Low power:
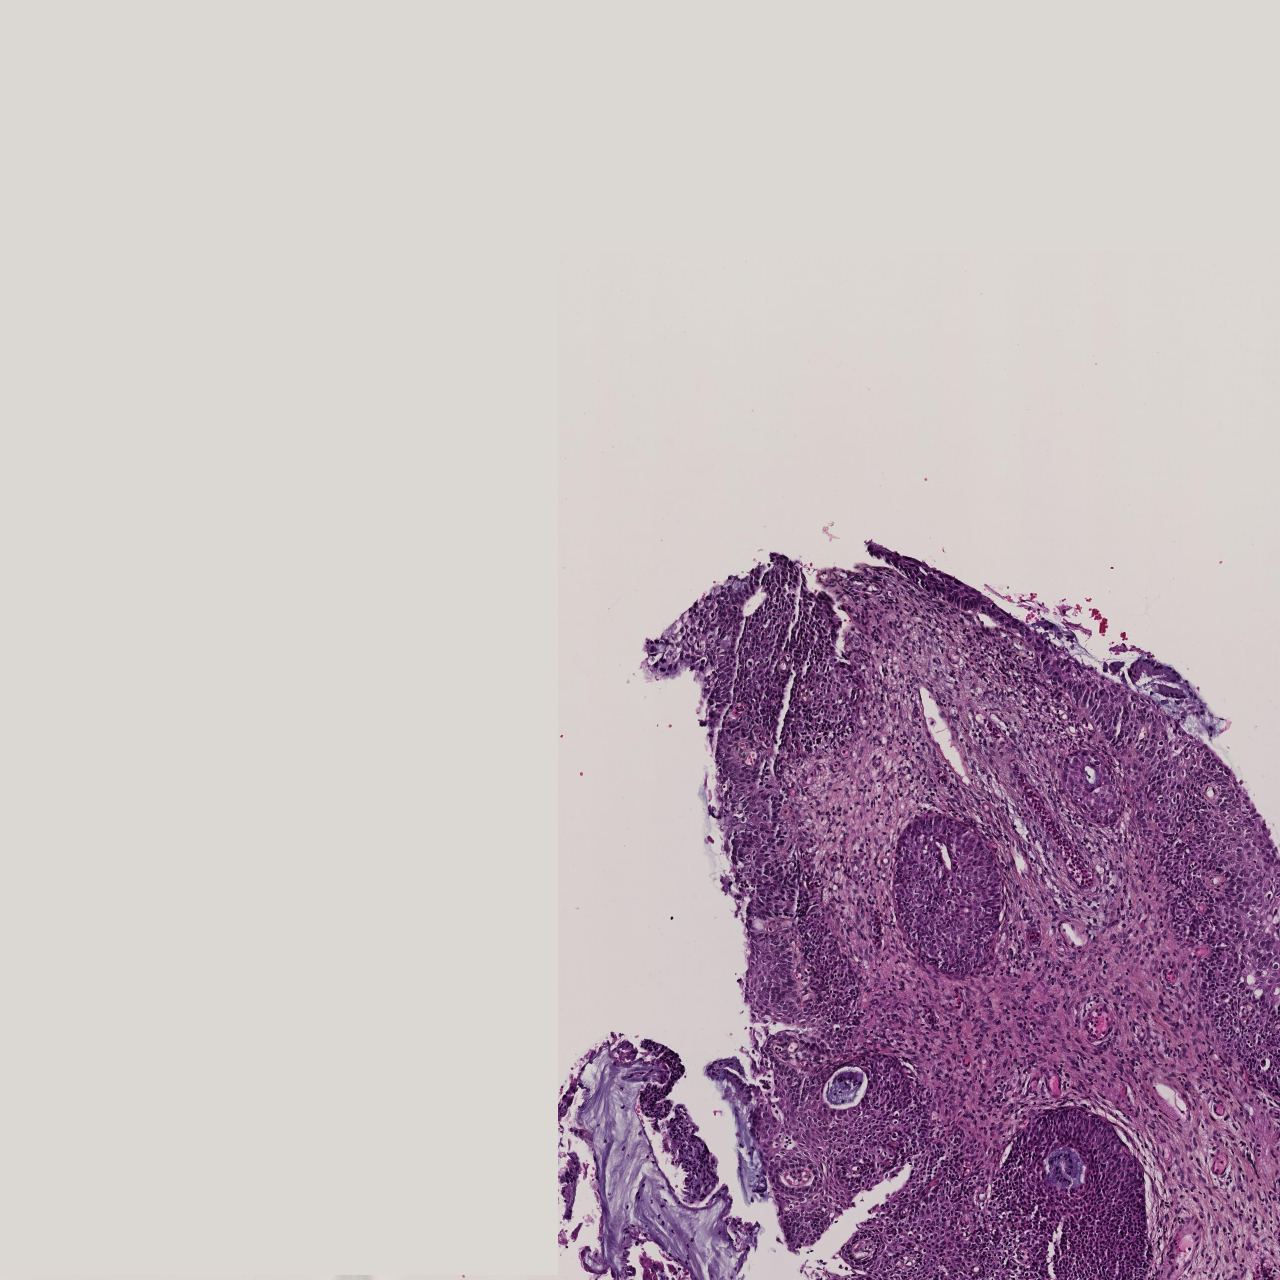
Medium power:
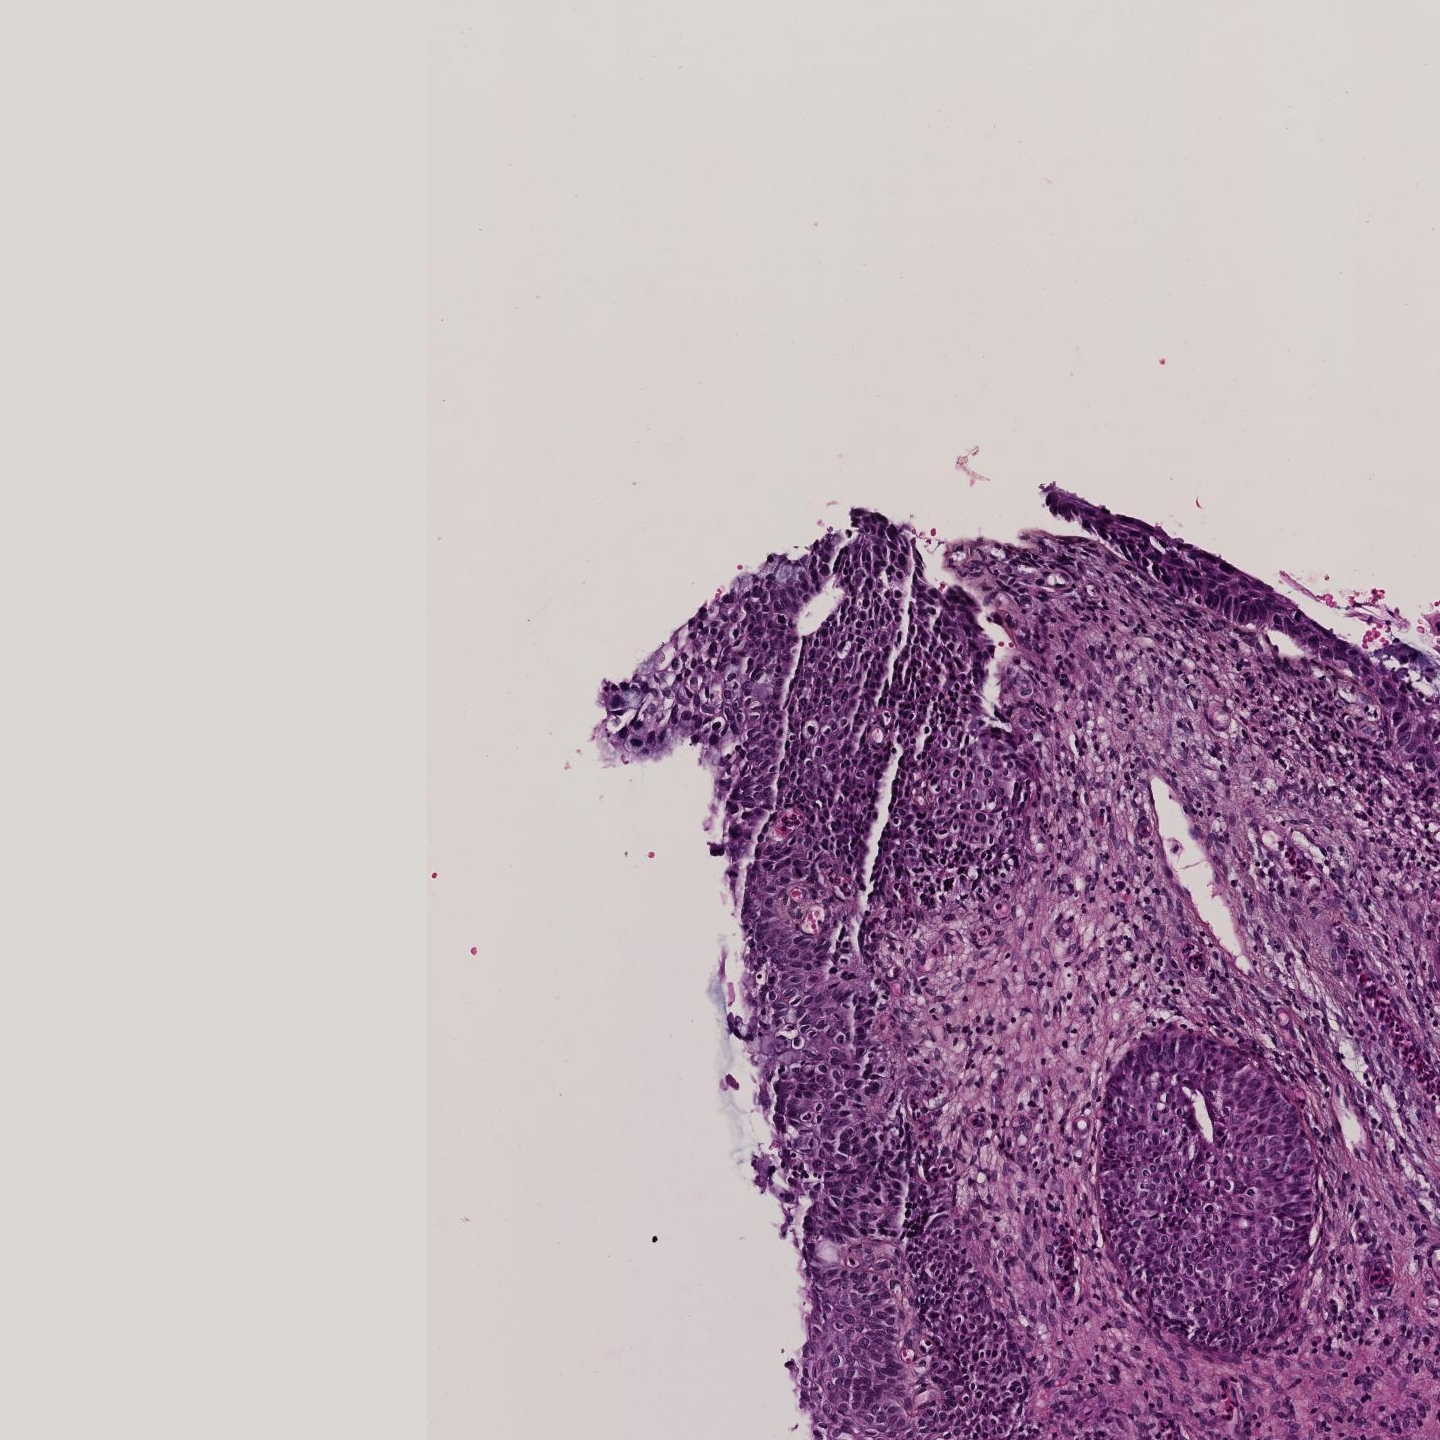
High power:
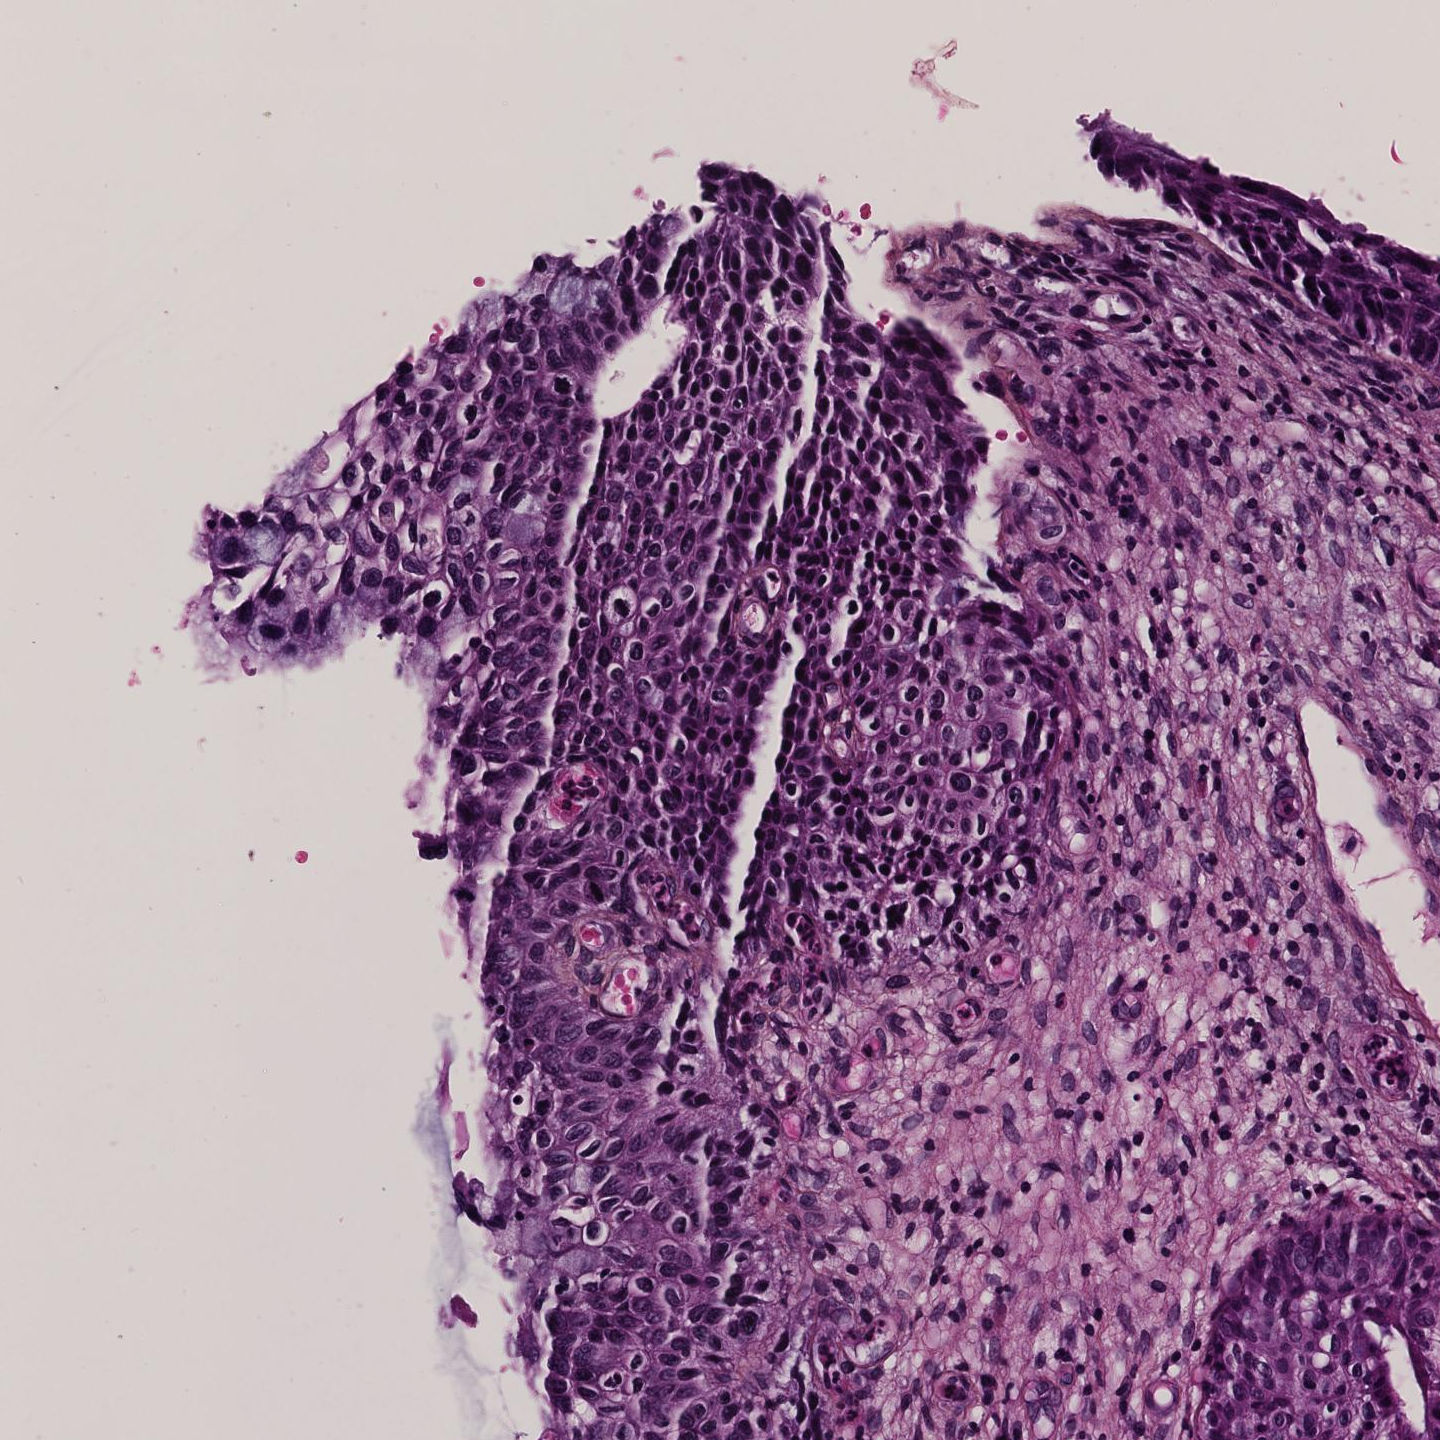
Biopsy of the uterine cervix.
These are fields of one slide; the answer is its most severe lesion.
High-grade squamous intraepithelial lesion.